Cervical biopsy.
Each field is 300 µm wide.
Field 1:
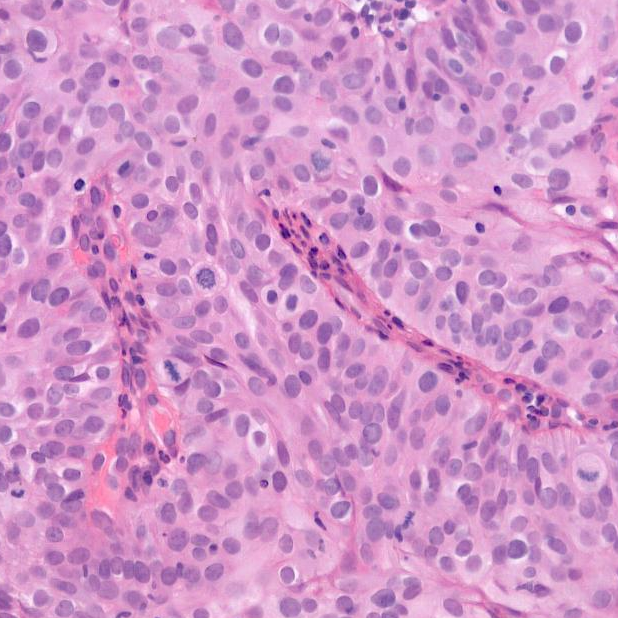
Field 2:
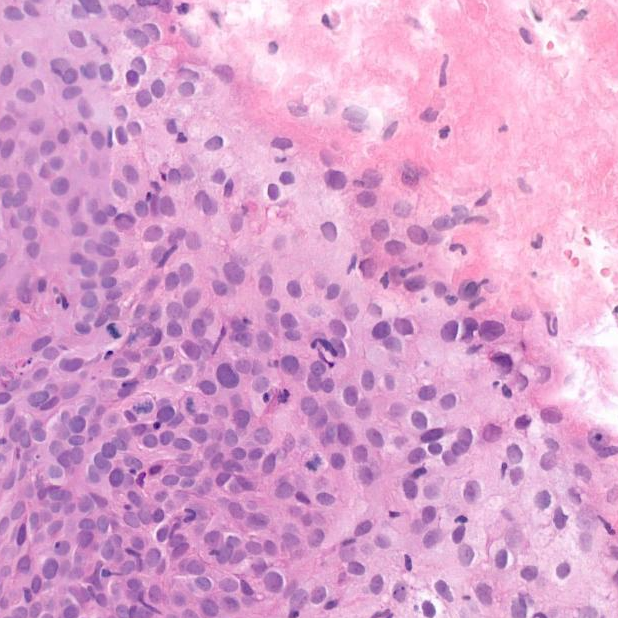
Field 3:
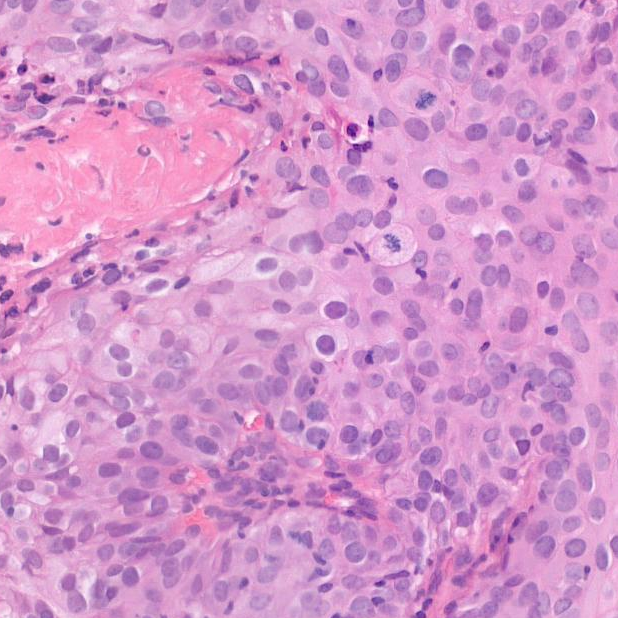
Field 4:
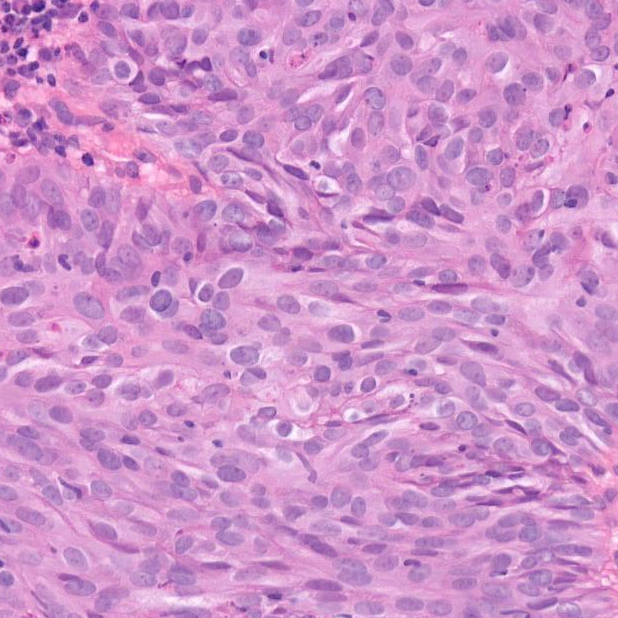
Field 1: invasive cancer (squamous carcinoma).
Field 2: invasive cancer (squamous carcinoma).
Field 3: invasive cancer (squamous carcinoma).
Field 4: invasive cancer (squamous carcinoma).